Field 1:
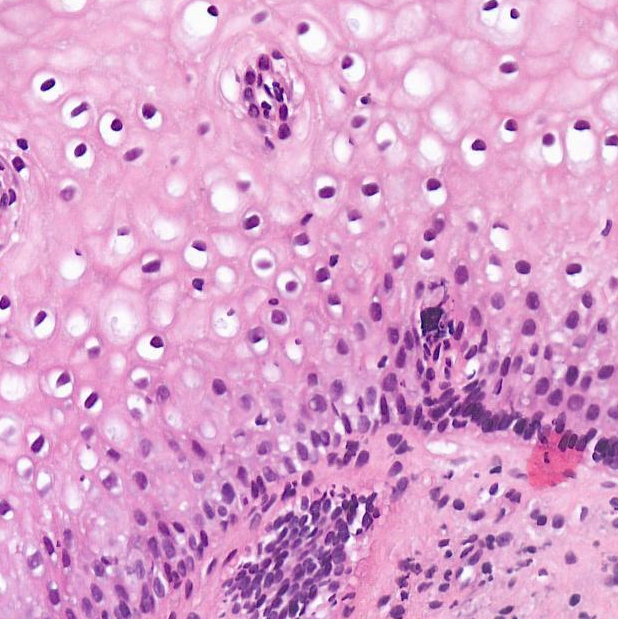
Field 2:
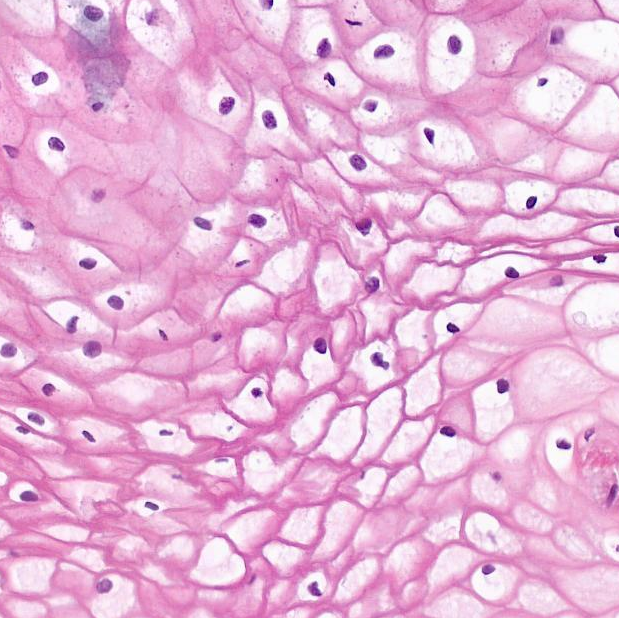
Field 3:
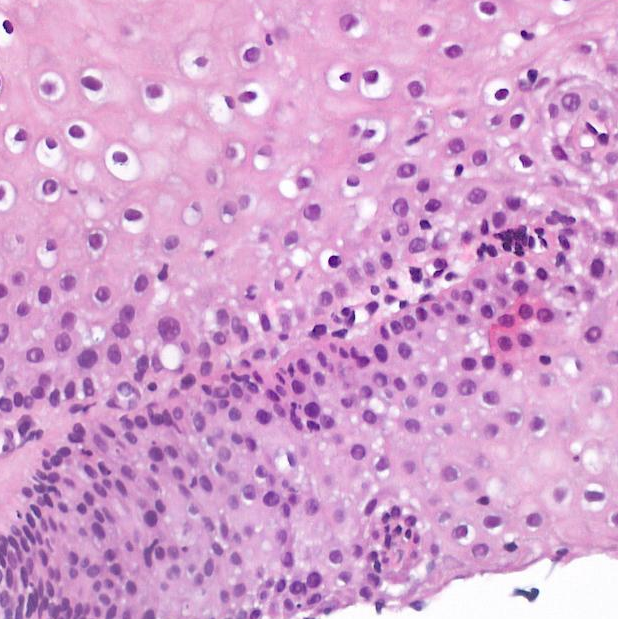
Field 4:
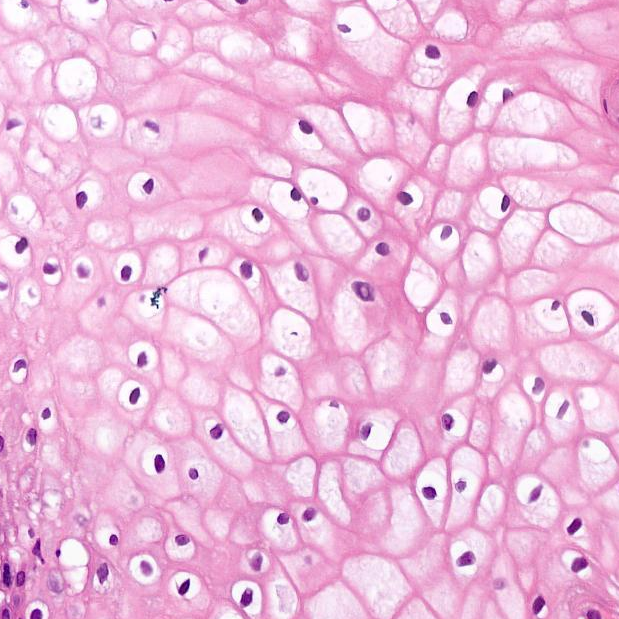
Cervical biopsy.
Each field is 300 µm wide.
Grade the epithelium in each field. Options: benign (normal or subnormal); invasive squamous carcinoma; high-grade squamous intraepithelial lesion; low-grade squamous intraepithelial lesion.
Field 1: benign (normal or subnormal).
Field 2: benign (normal or subnormal).
Field 3: benign (normal or subnormal).
Field 4: benign (normal or subnormal).